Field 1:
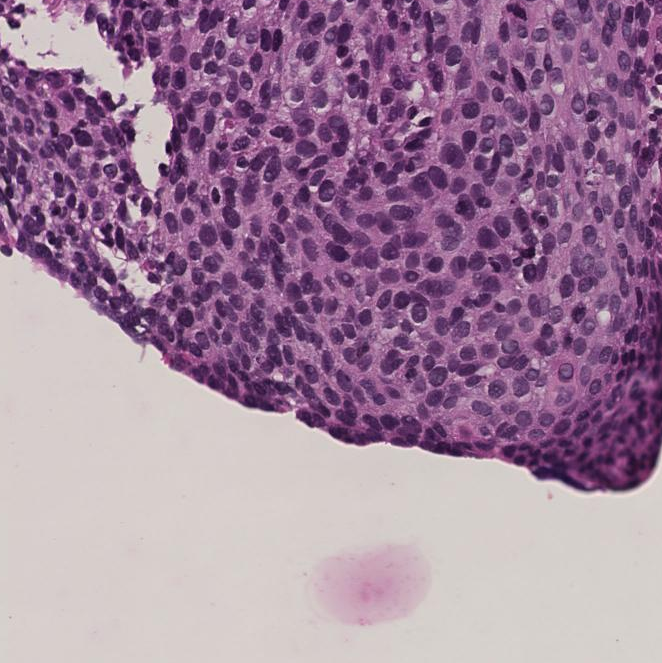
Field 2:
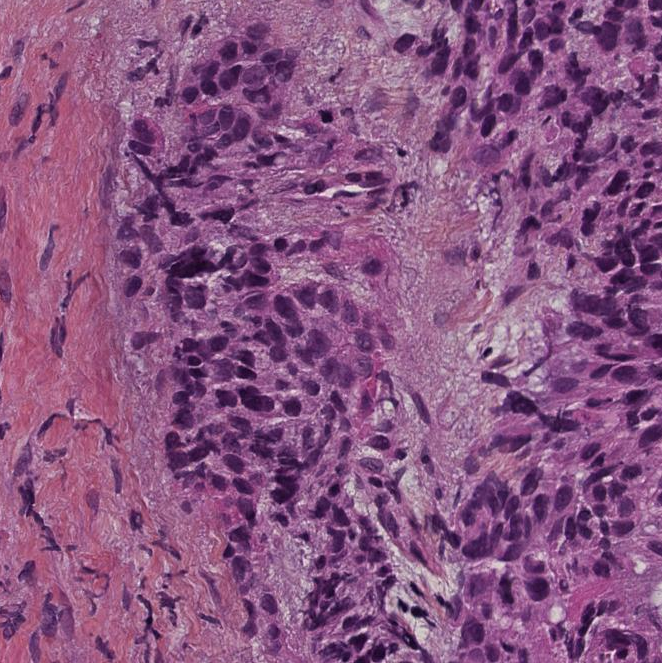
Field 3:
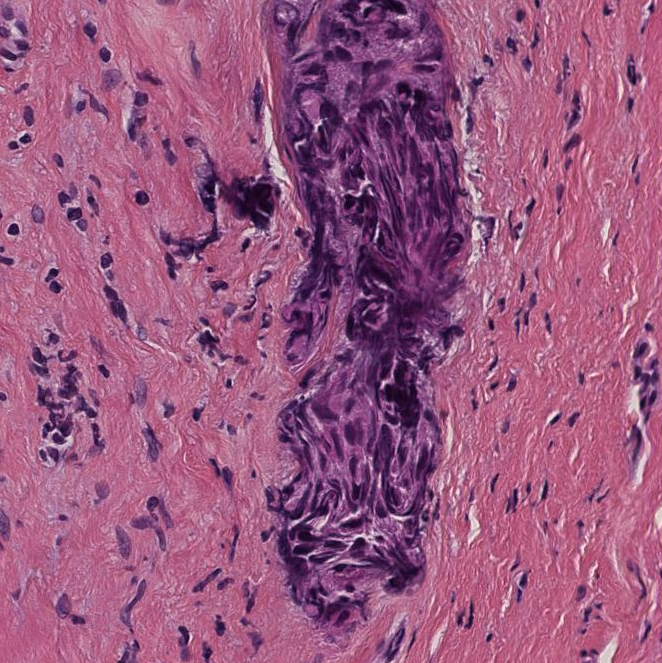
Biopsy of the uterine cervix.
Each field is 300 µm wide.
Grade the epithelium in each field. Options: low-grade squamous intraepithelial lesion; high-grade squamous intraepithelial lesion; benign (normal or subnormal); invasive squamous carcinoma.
Field 1: high-grade squamous intraepithelial lesion.
Field 2: invasive squamous carcinoma.
Field 3: invasive squamous carcinoma.